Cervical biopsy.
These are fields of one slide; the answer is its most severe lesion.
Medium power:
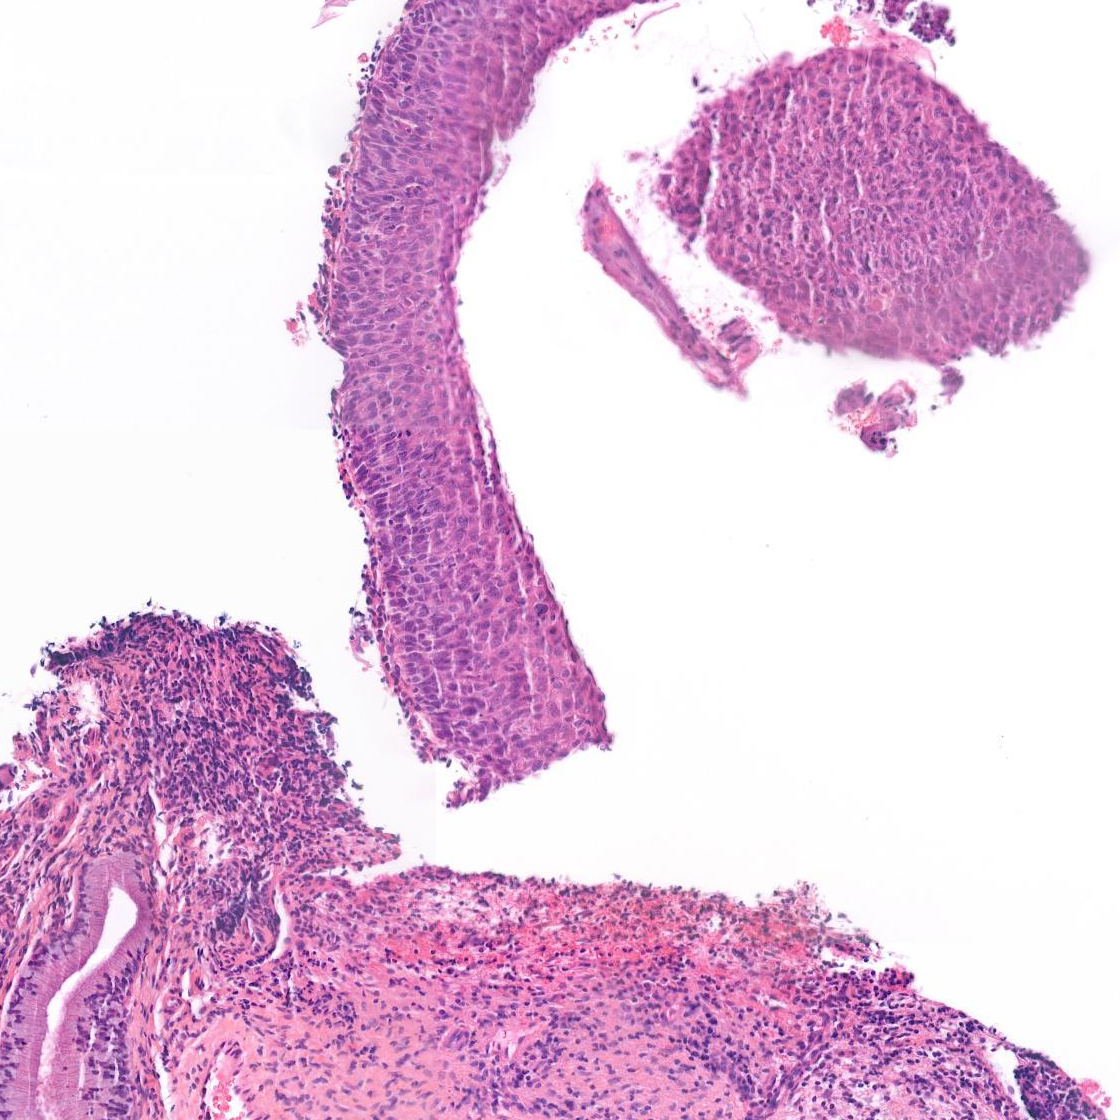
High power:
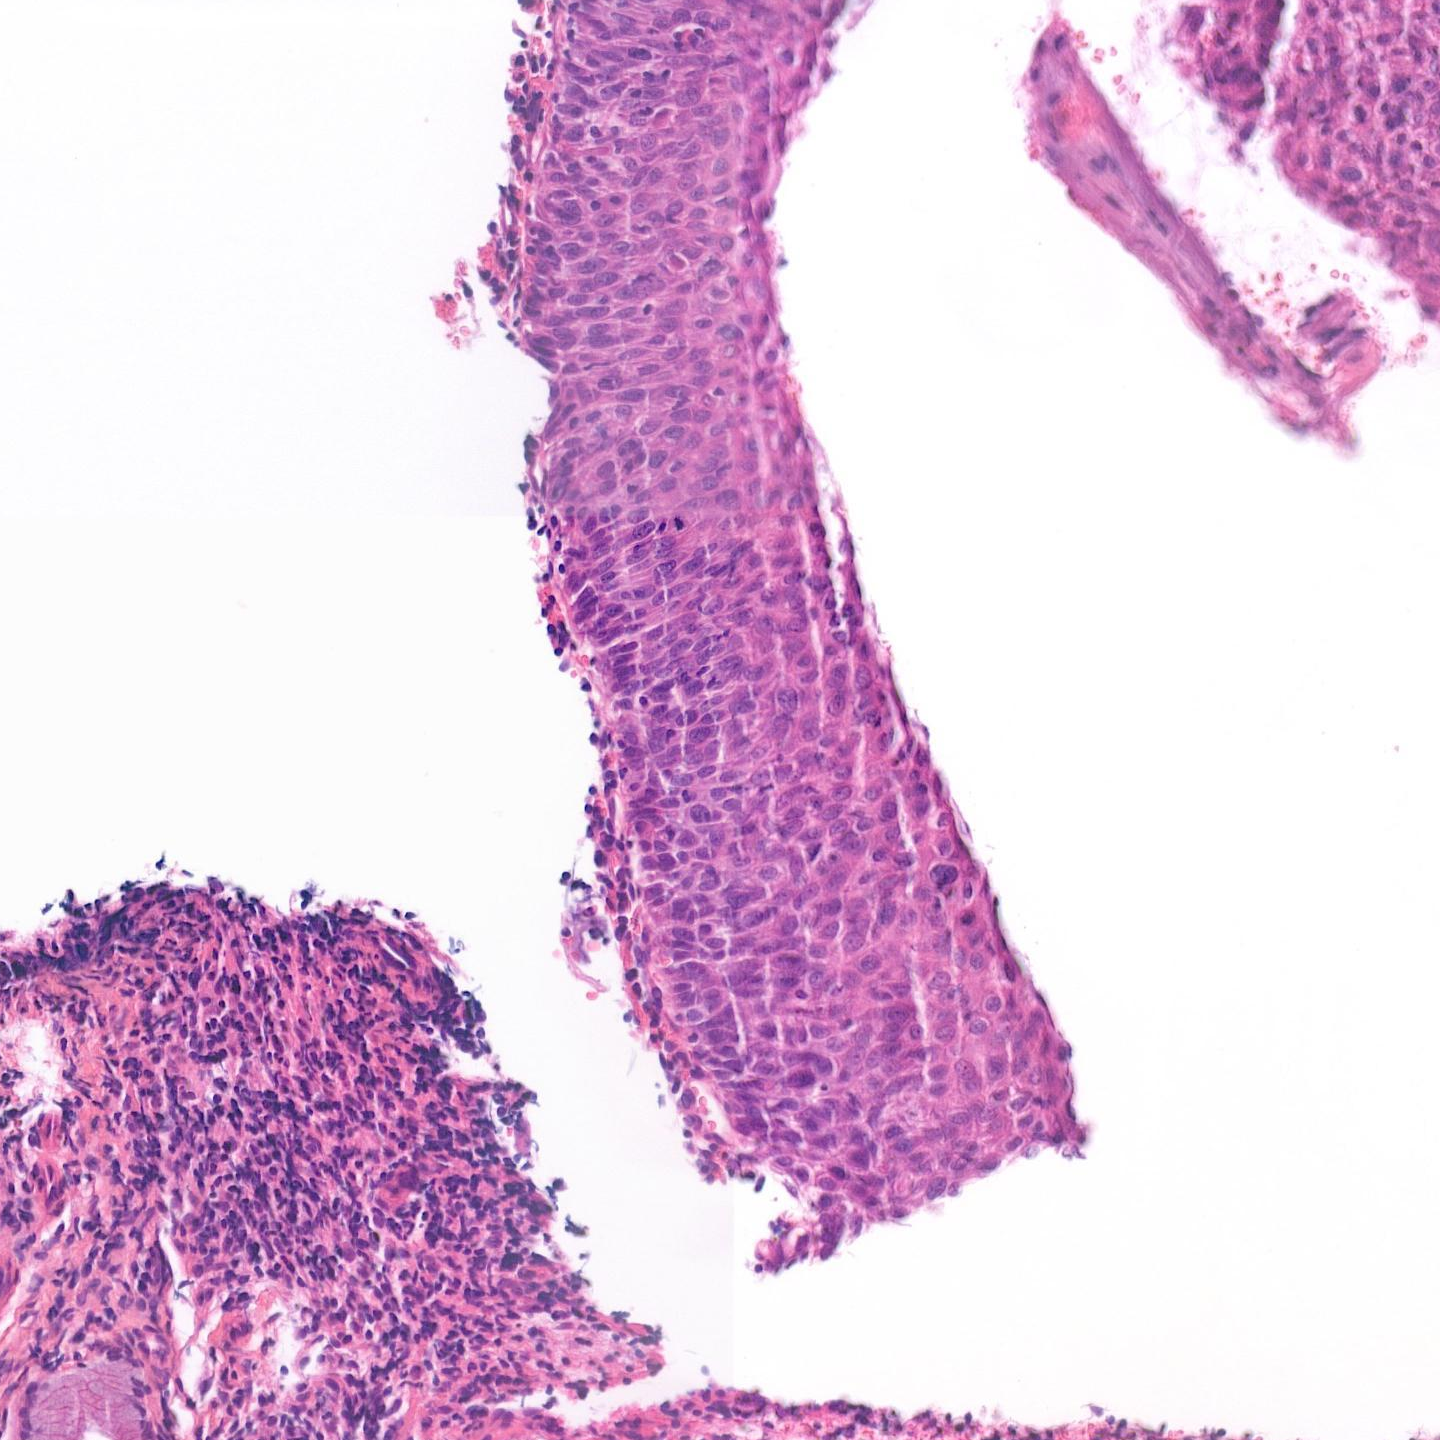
Slide grade: HSIL (high-grade squamous intraepithelial lesion).